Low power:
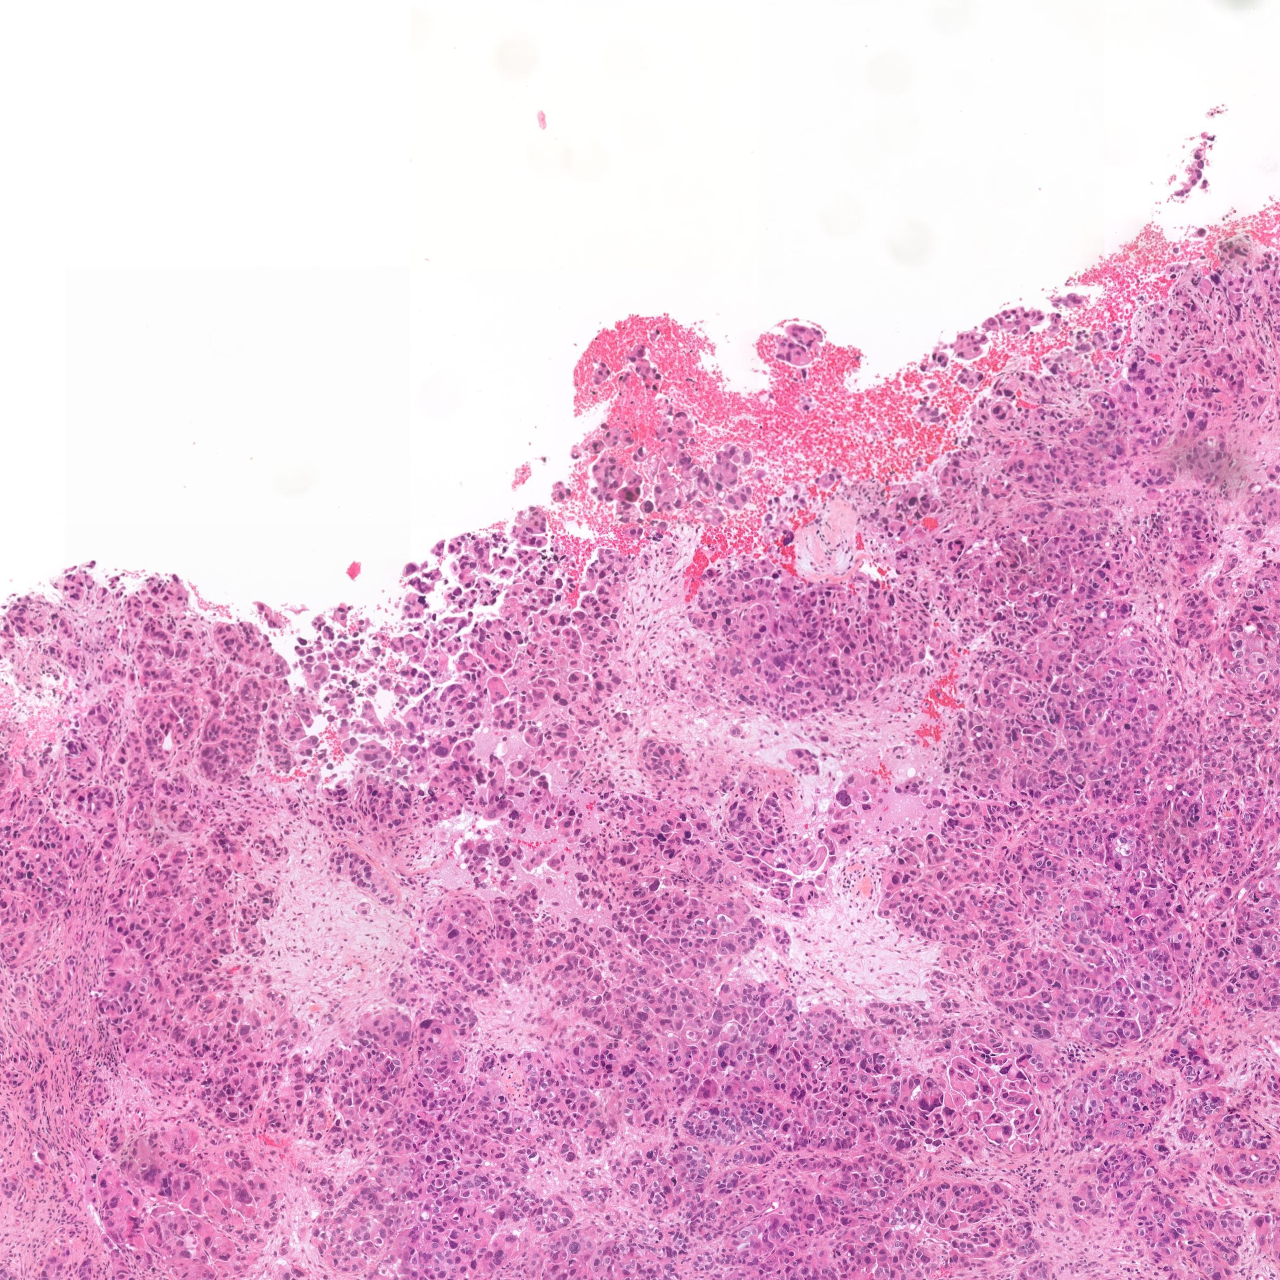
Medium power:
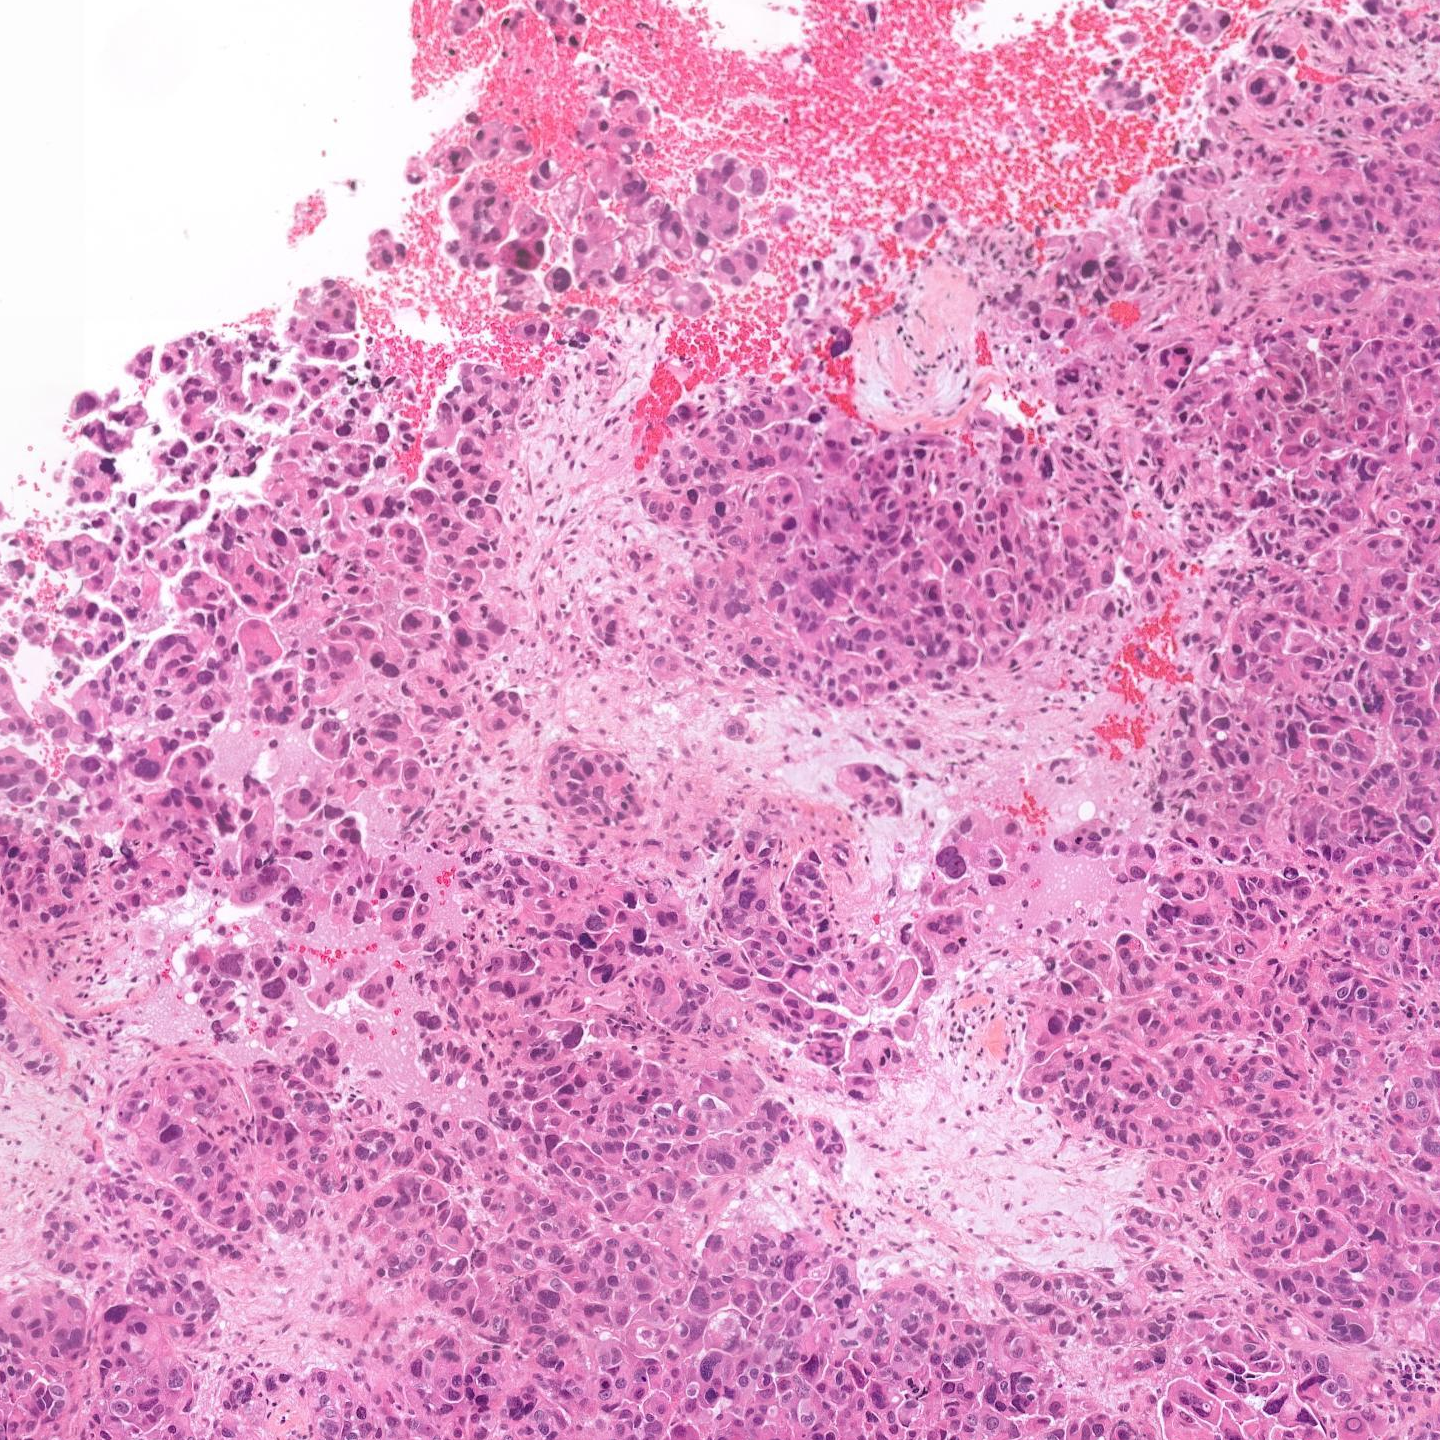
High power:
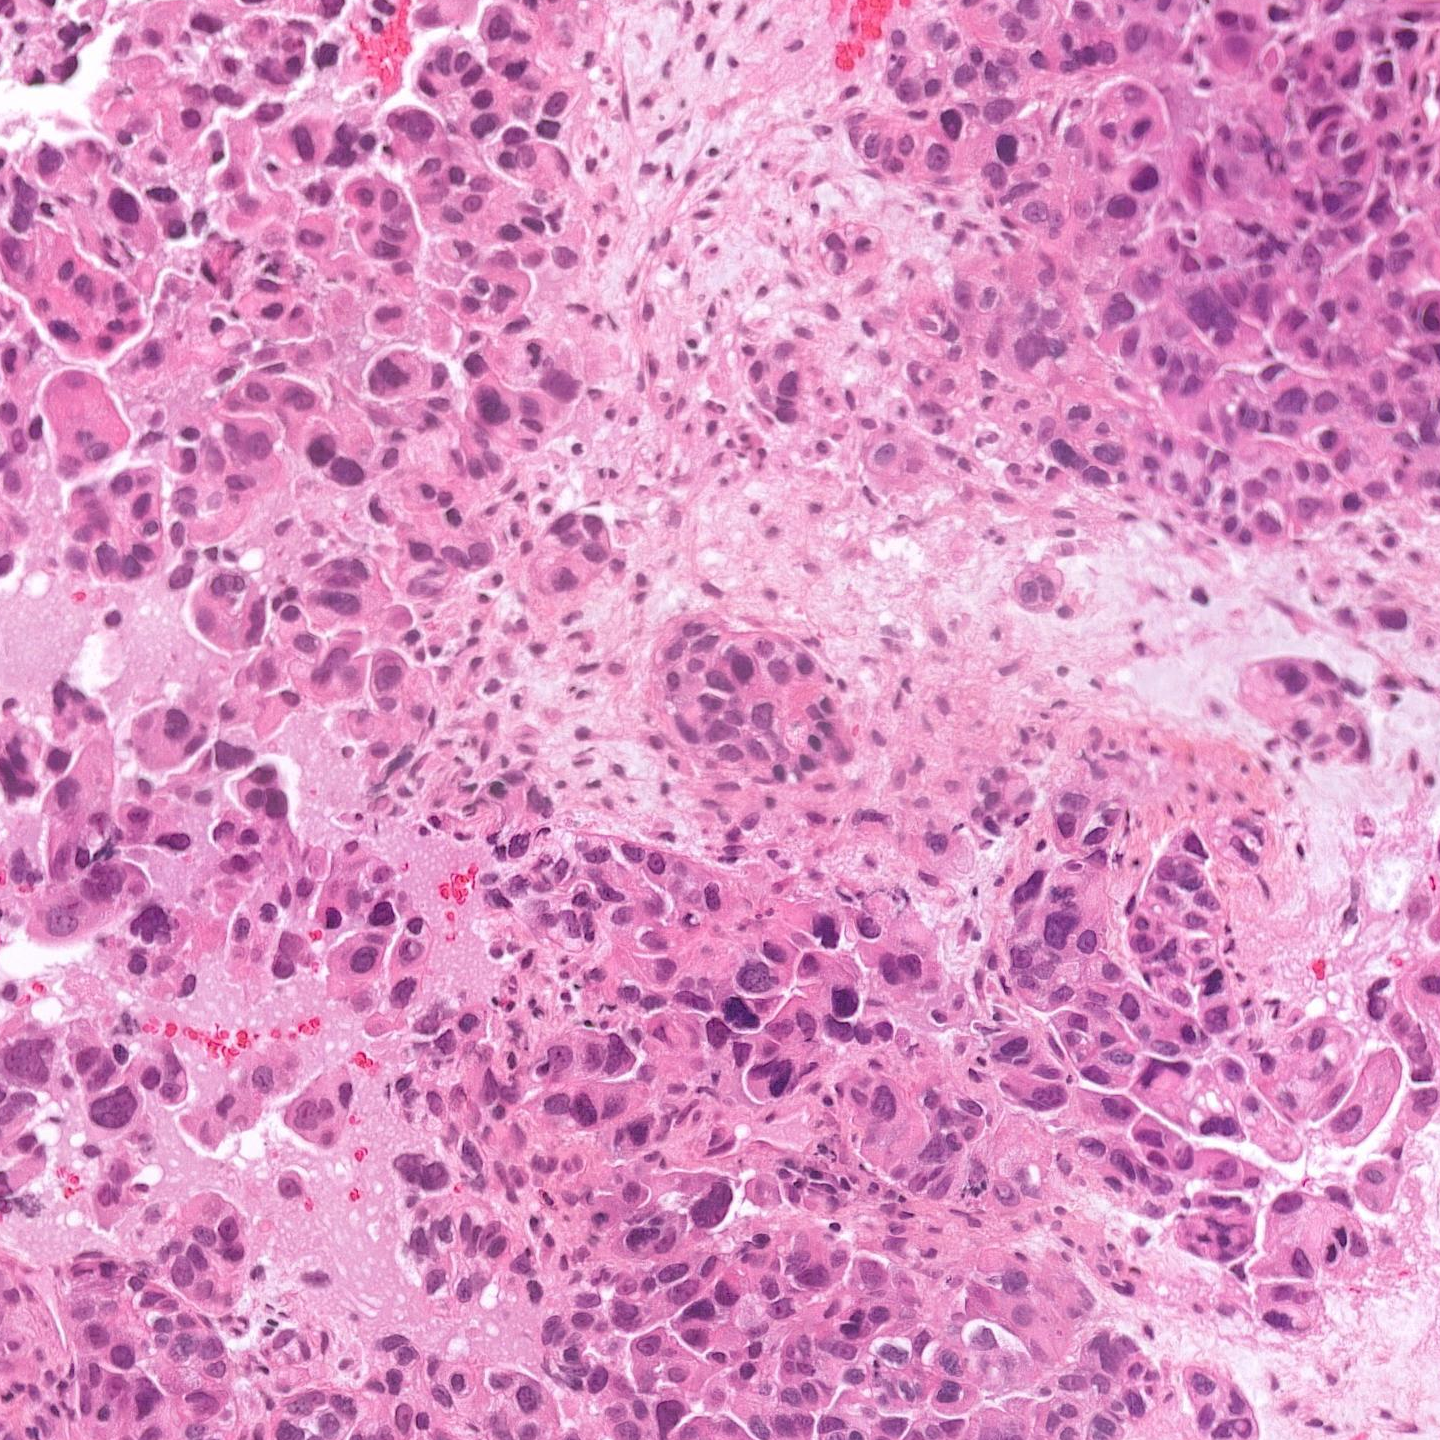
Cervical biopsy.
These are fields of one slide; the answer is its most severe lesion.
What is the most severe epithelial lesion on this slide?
Slide grade: invasive cancer (squamous carcinoma).